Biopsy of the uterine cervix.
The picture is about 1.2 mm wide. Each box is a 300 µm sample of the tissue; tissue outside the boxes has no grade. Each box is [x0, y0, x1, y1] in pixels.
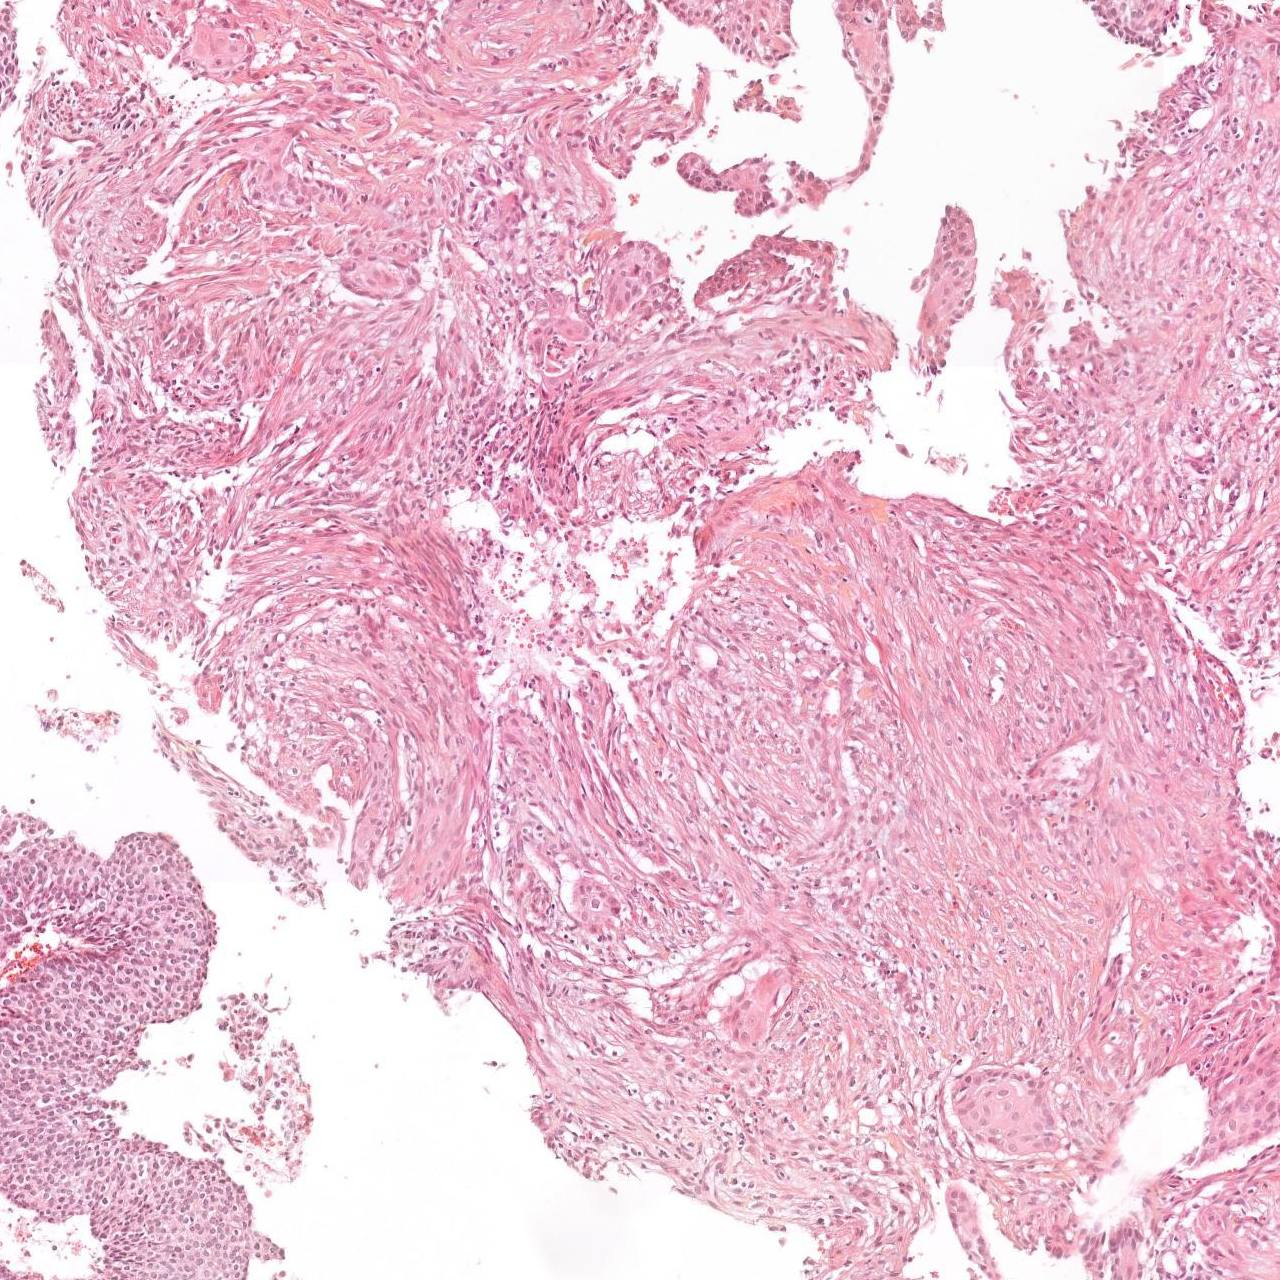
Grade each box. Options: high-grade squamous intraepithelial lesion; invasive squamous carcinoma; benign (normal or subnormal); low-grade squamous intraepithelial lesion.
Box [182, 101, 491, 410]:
Invasive squamous carcinoma.
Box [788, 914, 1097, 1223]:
Invasive squamous carcinoma.